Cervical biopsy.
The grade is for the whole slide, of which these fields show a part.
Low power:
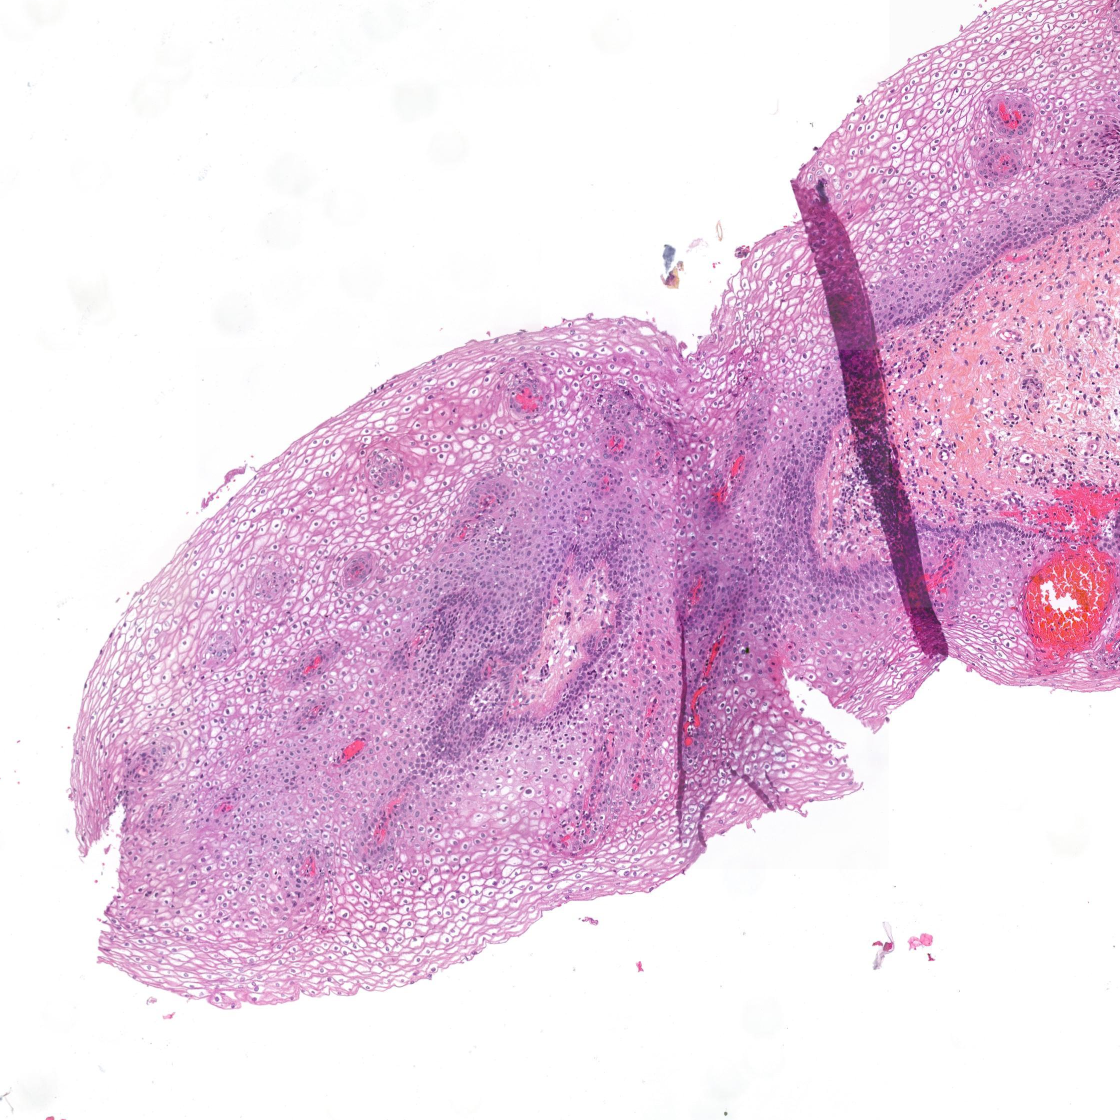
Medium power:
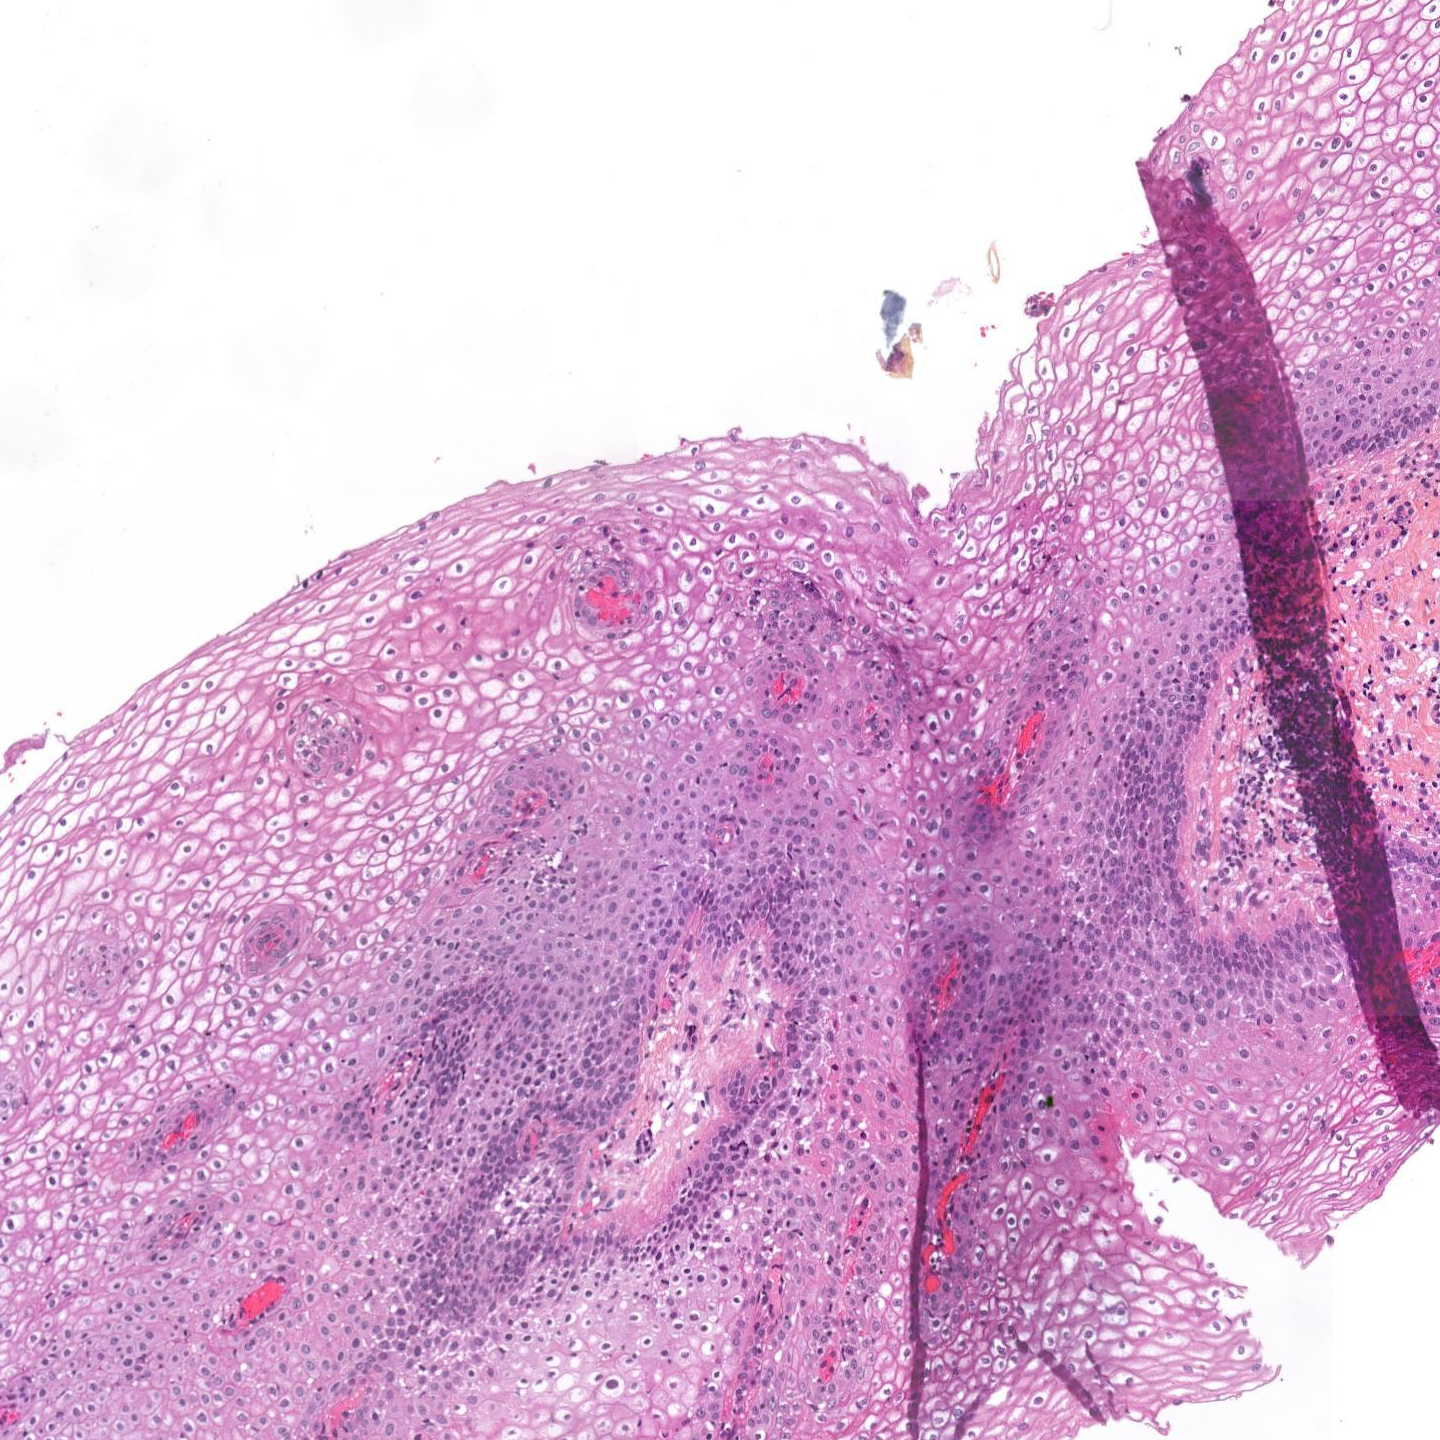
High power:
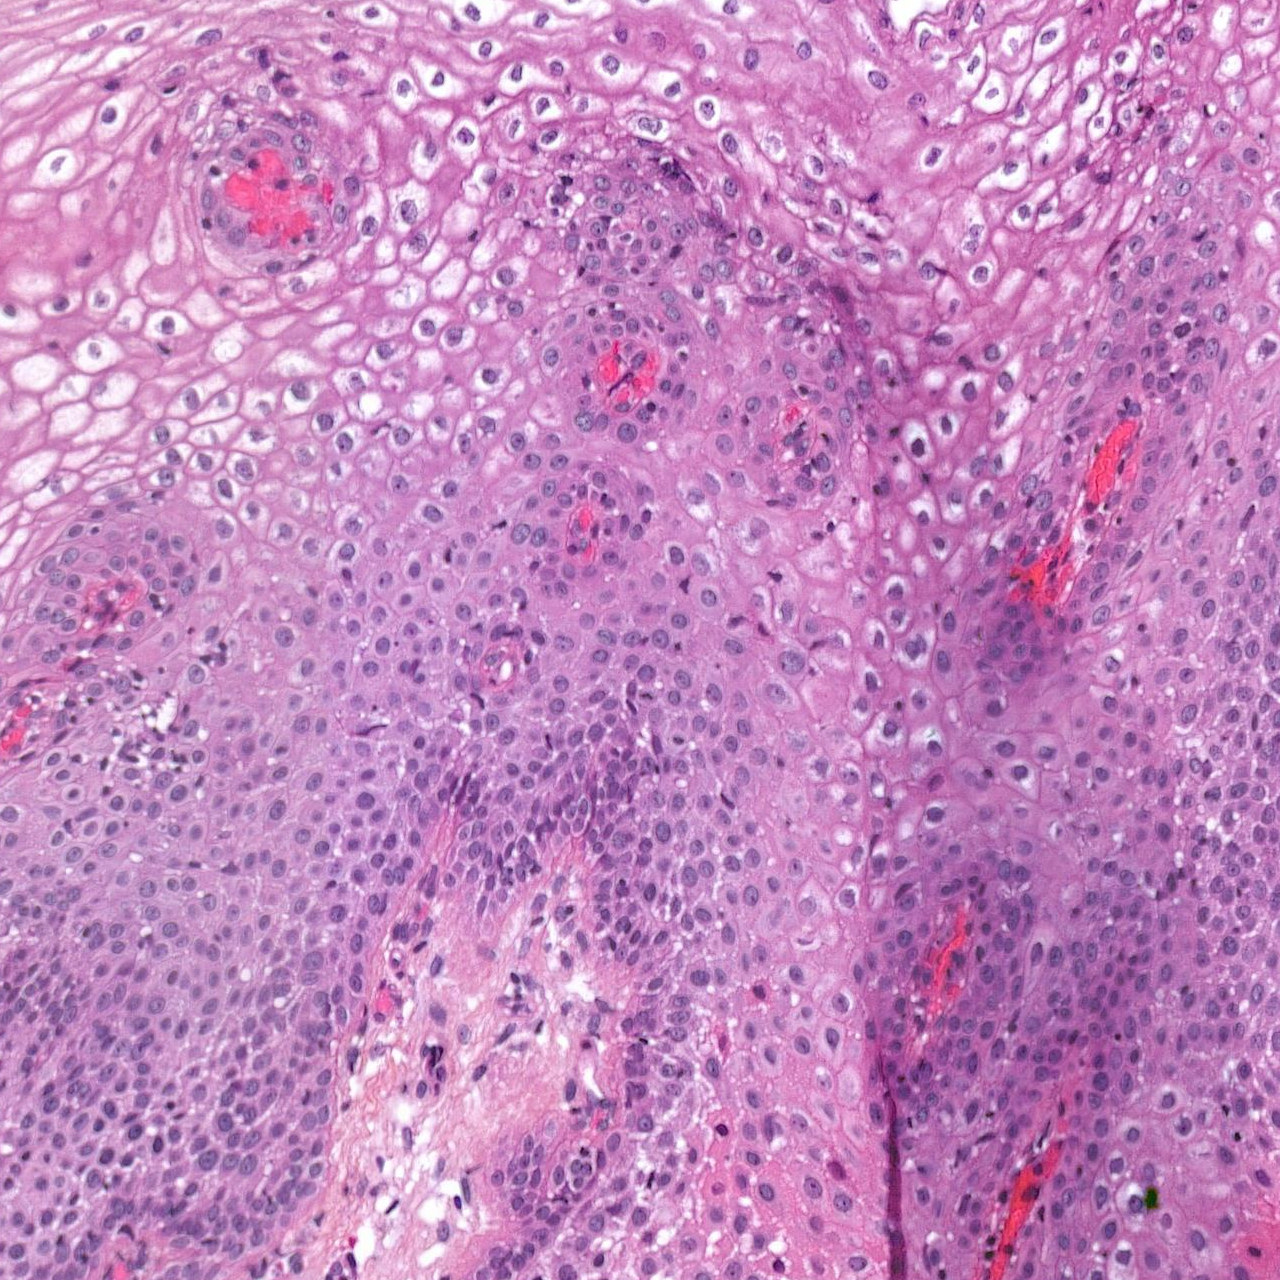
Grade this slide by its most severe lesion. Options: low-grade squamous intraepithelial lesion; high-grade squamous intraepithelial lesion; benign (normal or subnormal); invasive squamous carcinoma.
Benign (normal or subnormal).